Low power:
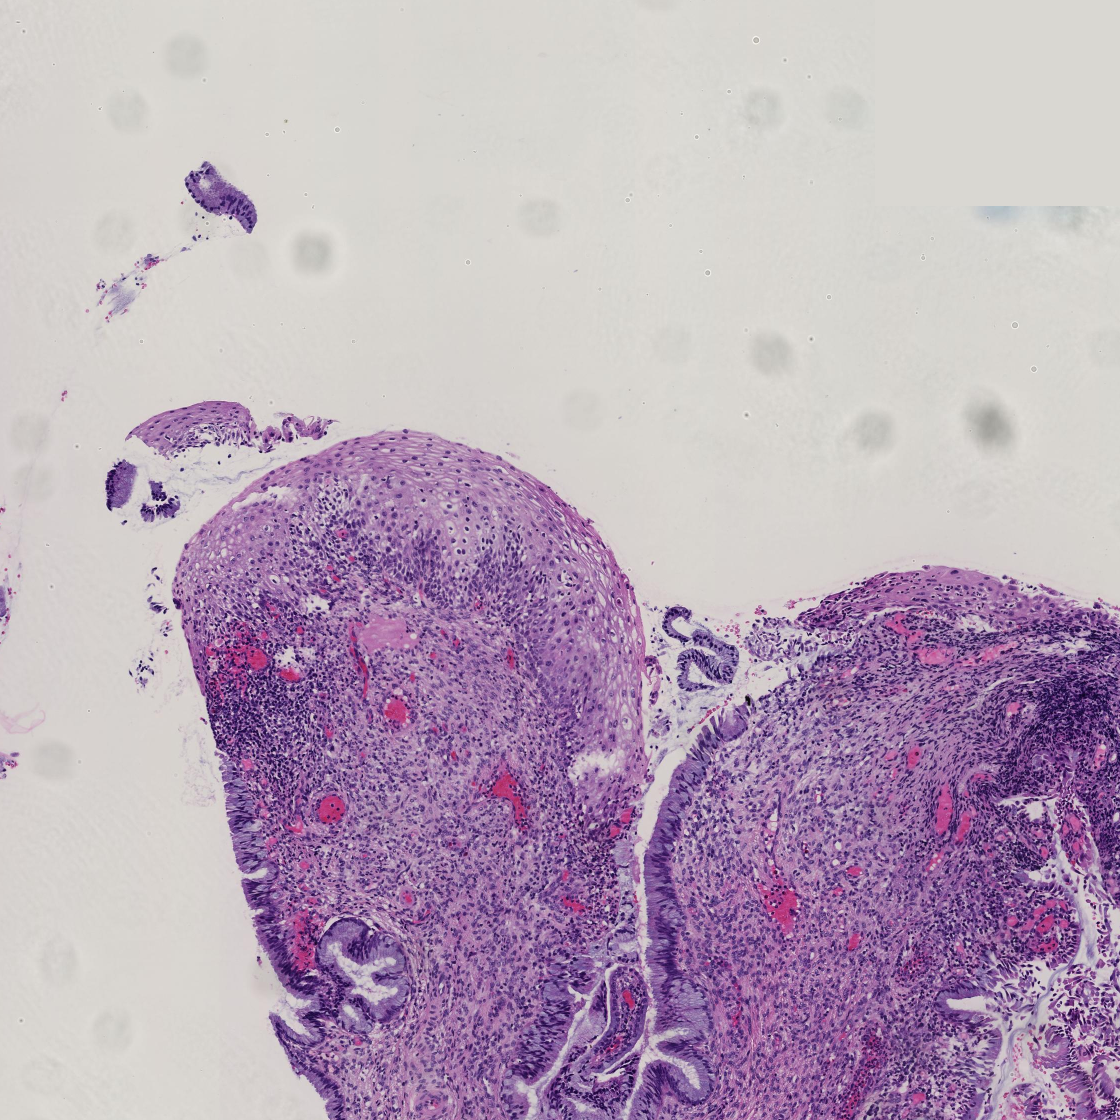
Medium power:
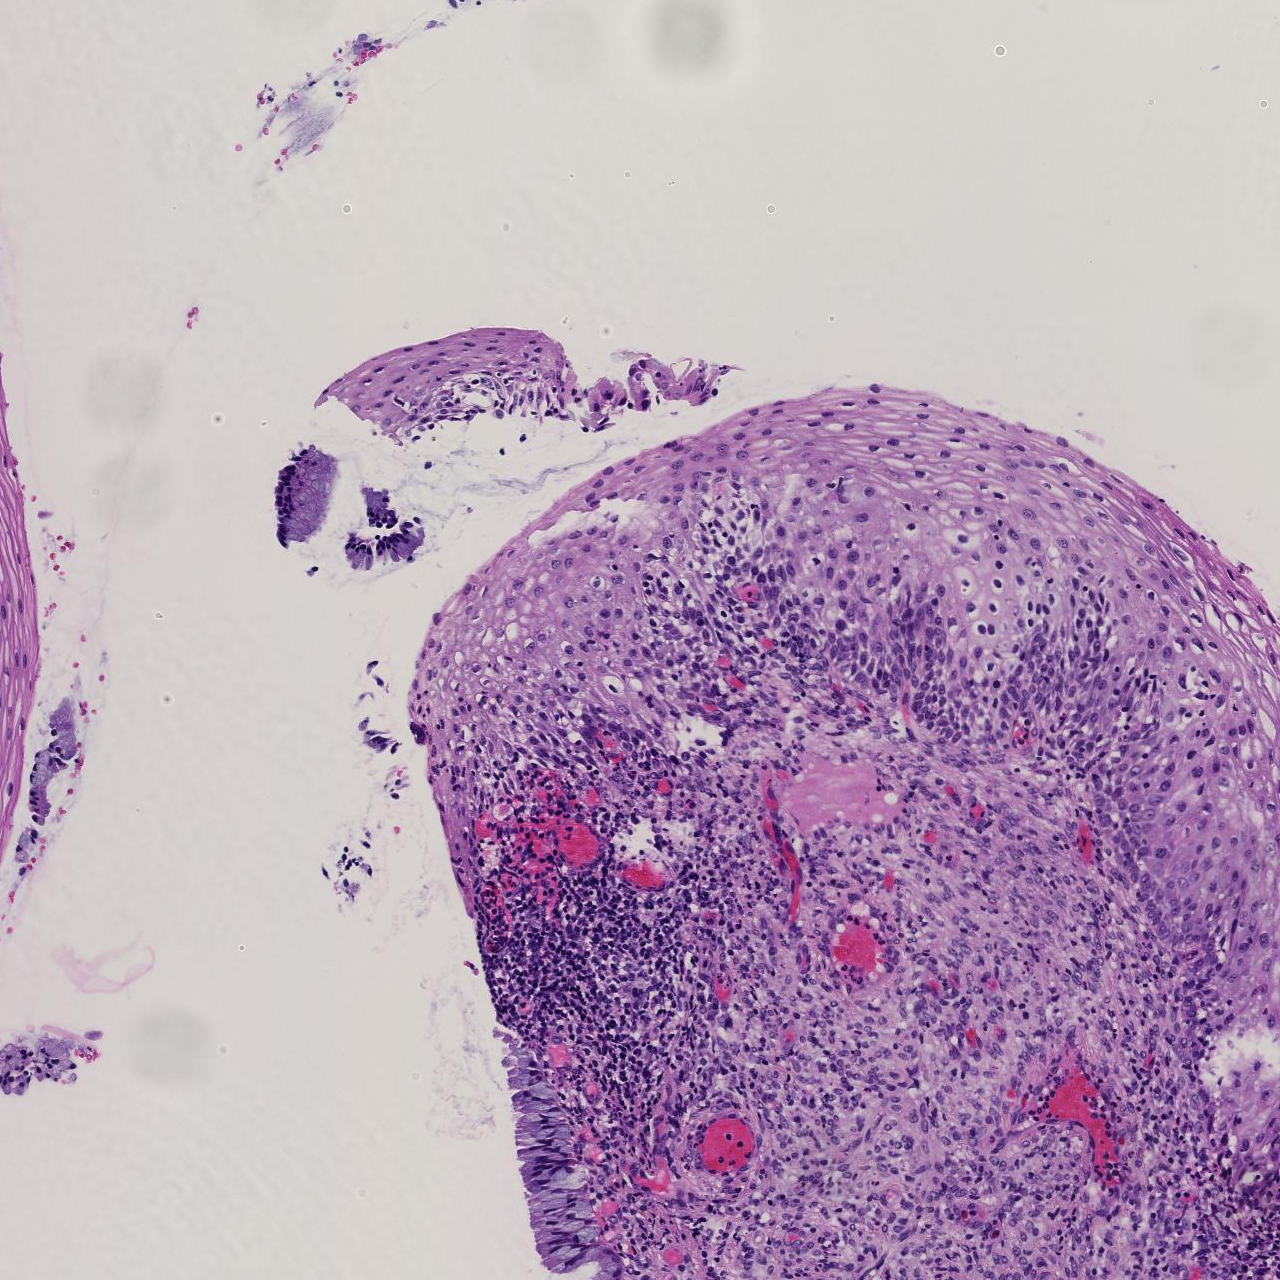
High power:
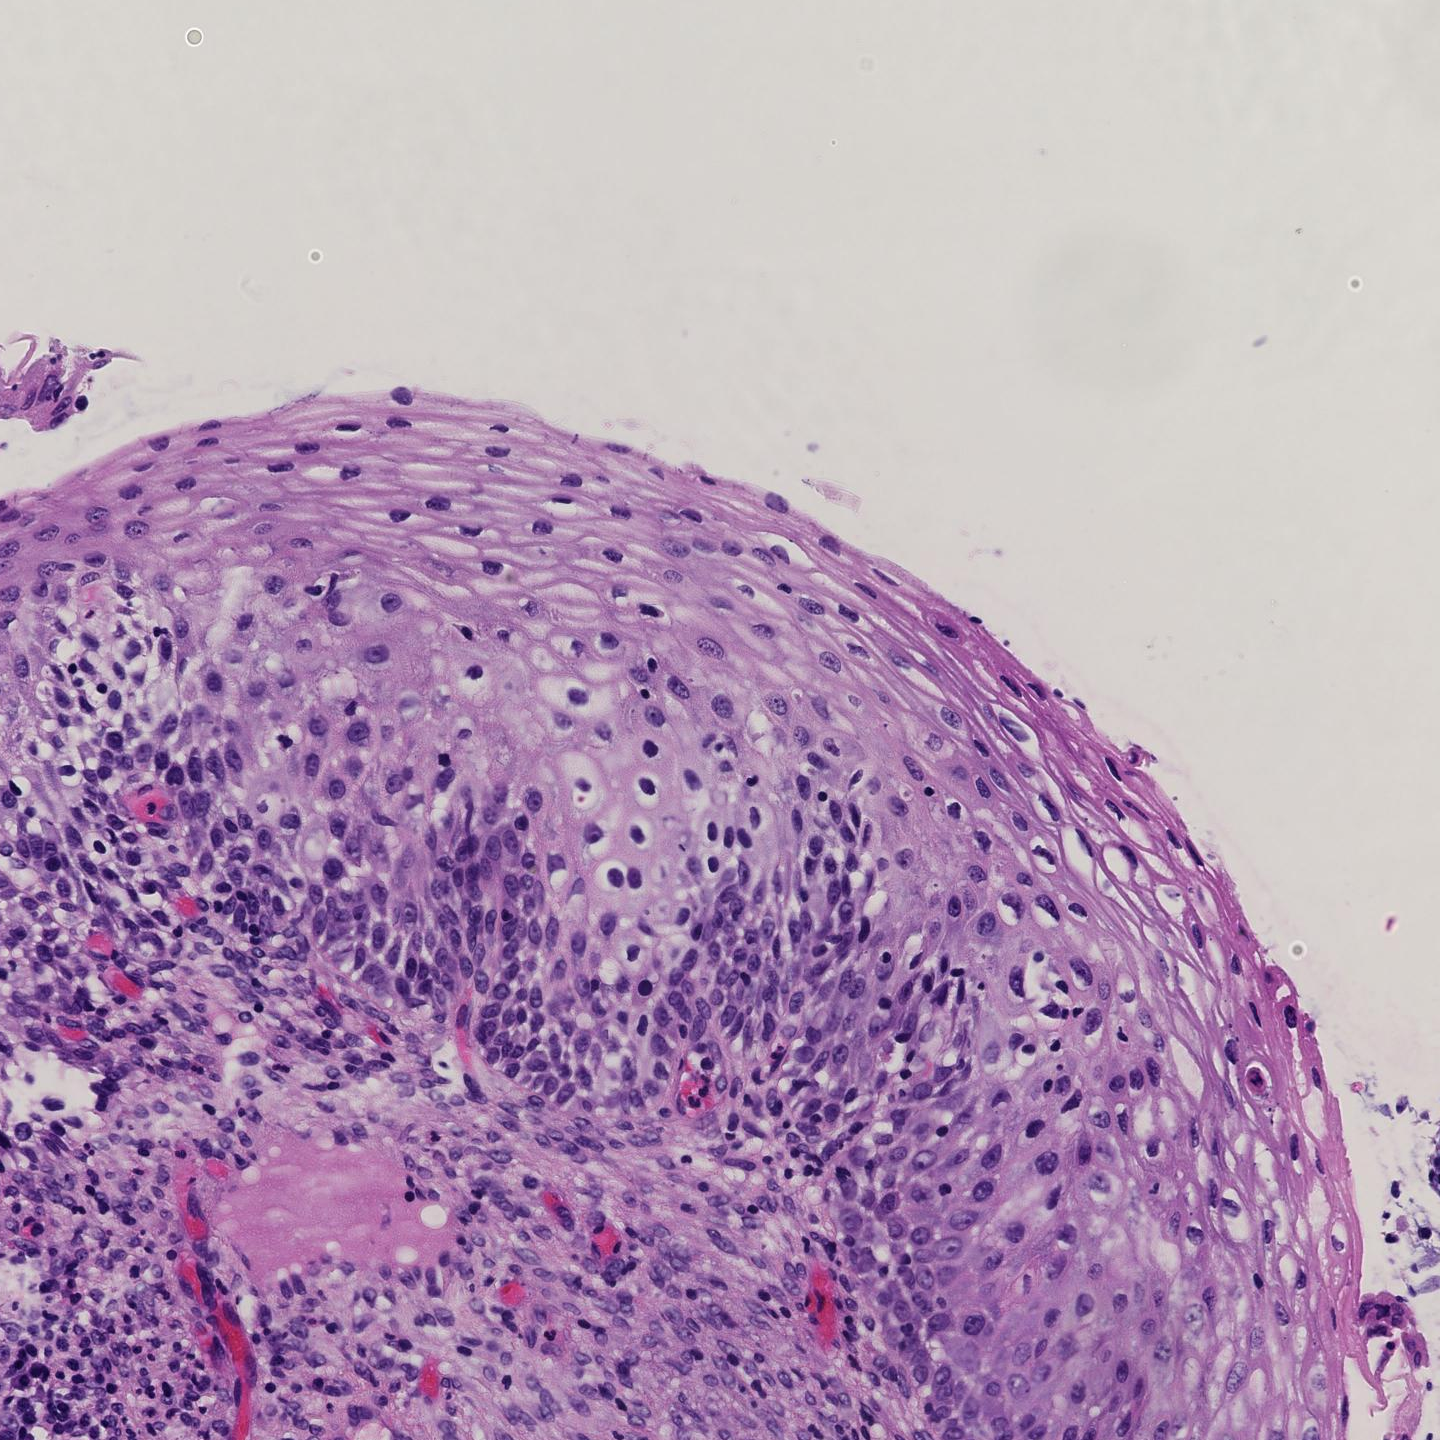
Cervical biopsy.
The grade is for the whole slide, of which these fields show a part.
Low-grade squamous intraepithelial lesion.